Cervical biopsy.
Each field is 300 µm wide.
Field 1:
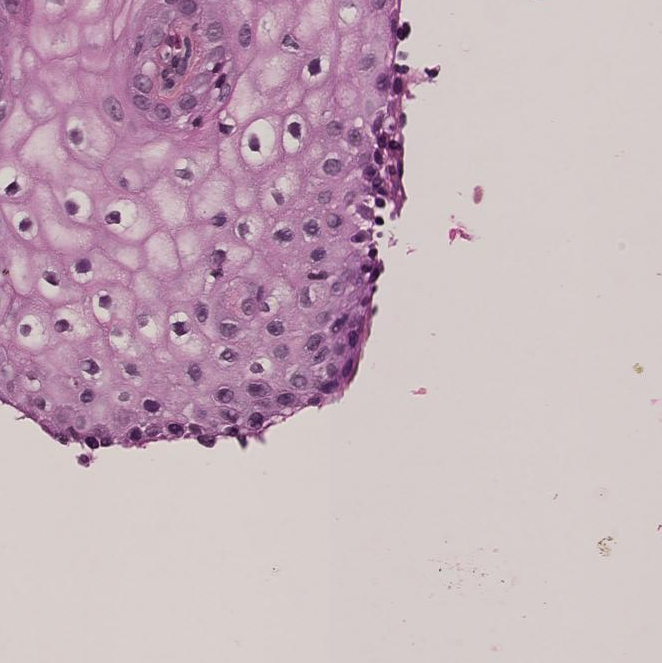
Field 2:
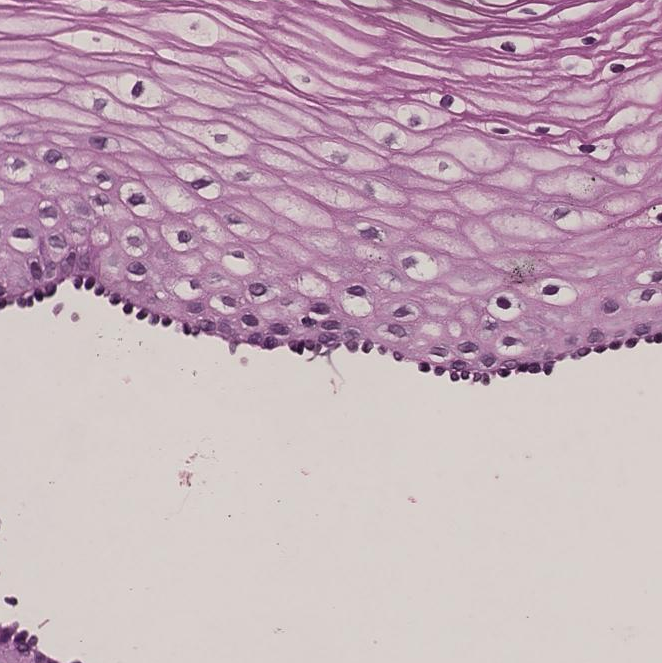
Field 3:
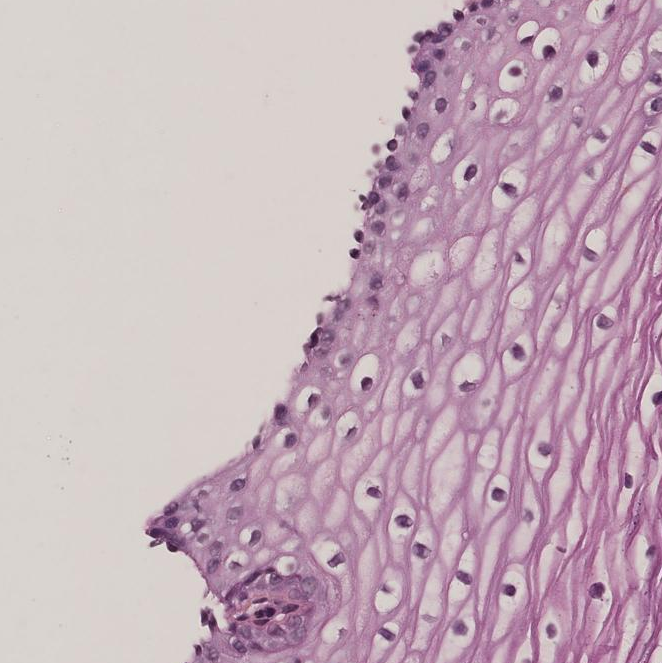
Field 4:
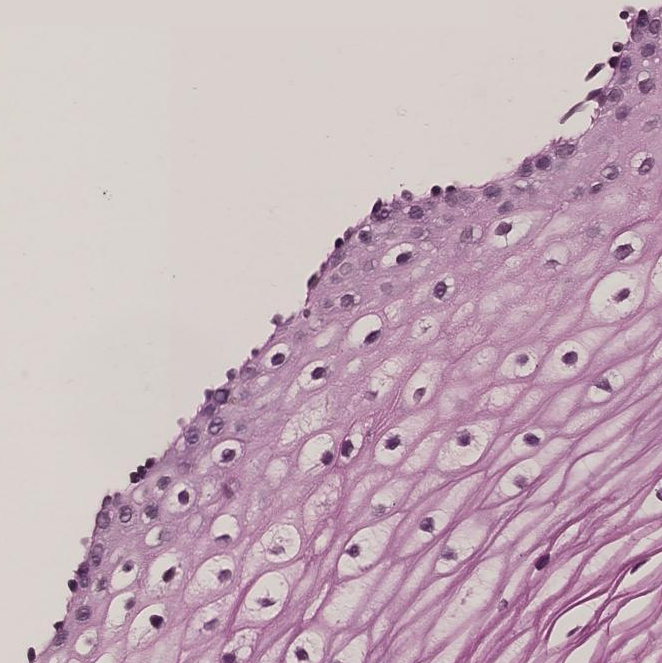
Field 1: benign.
Field 2: benign.
Field 3: benign.
Field 4: benign.